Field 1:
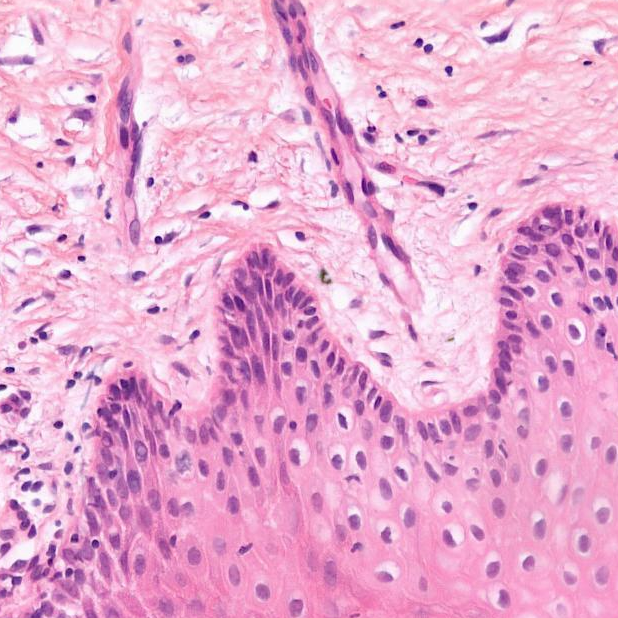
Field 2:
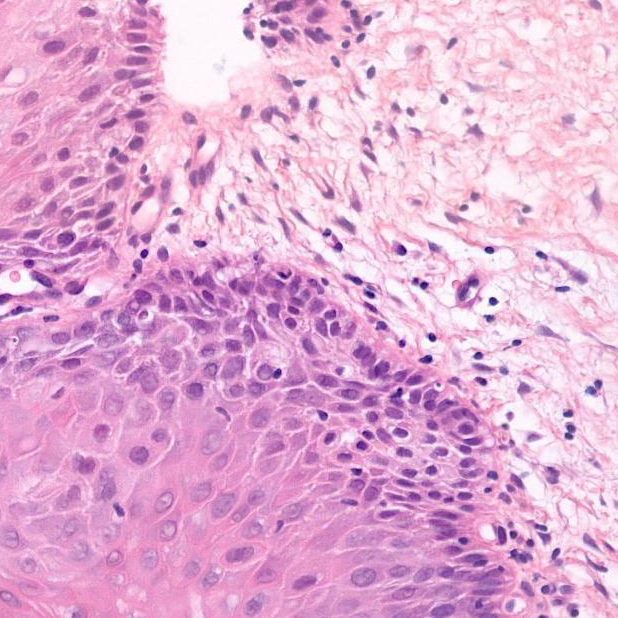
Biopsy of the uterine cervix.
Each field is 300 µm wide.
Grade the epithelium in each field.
Field 1: benign (normal or subnormal).
Field 2: low-grade squamous intraepithelial lesion.